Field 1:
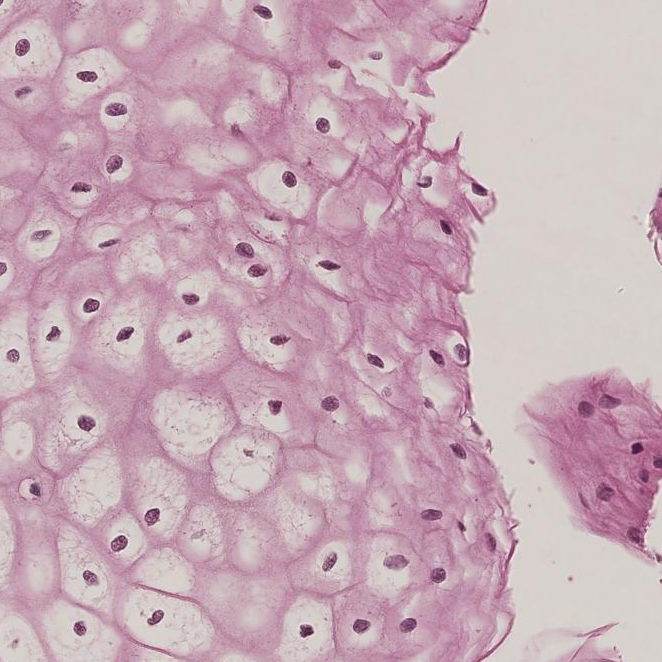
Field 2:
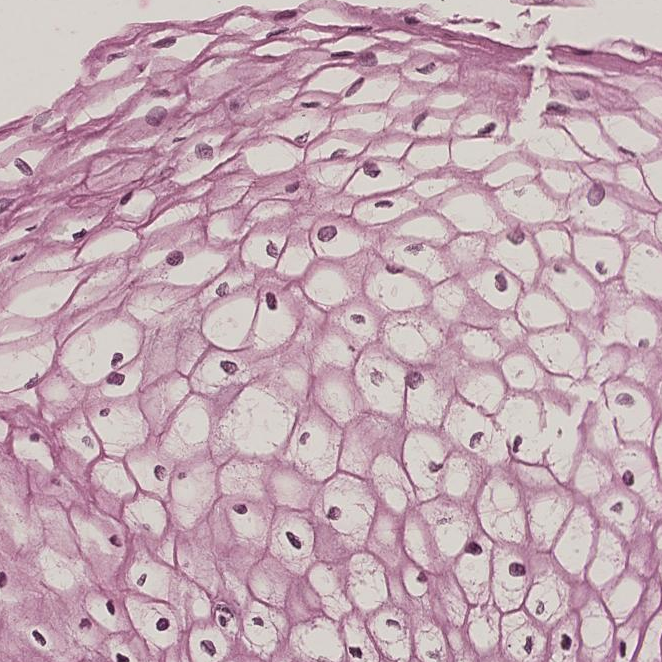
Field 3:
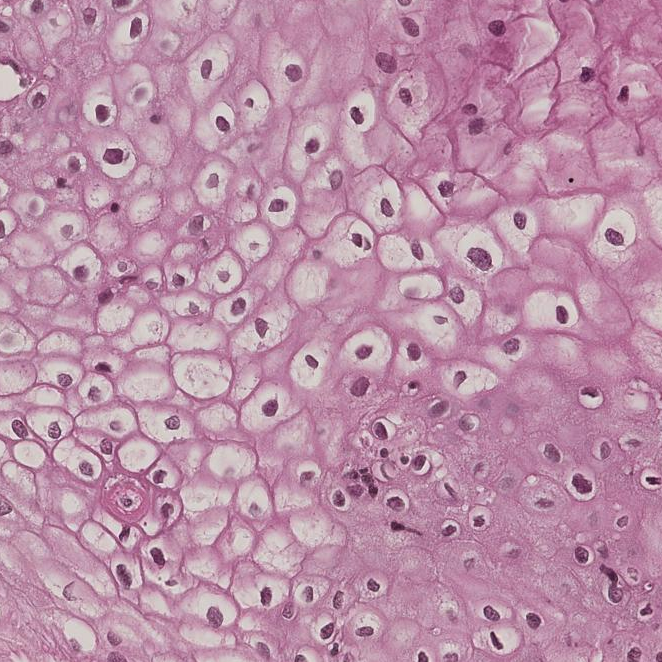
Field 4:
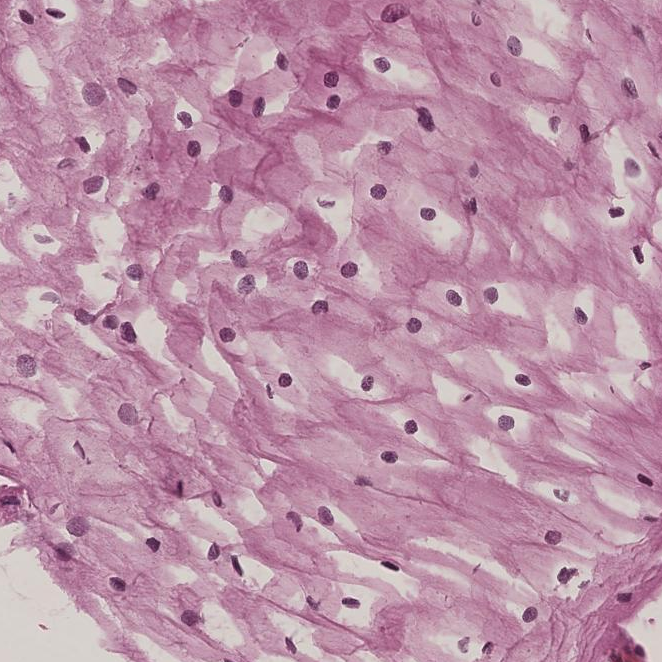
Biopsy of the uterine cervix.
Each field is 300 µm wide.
Field 1: benign.
Field 2: benign.
Field 3: benign.
Field 4: benign.